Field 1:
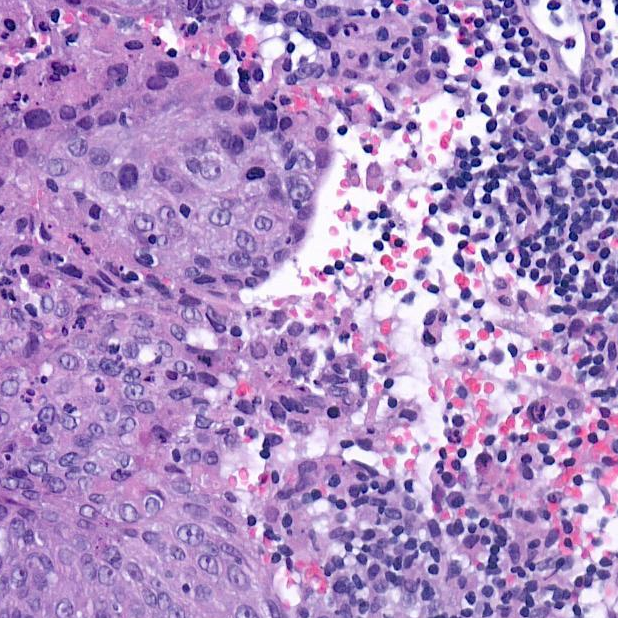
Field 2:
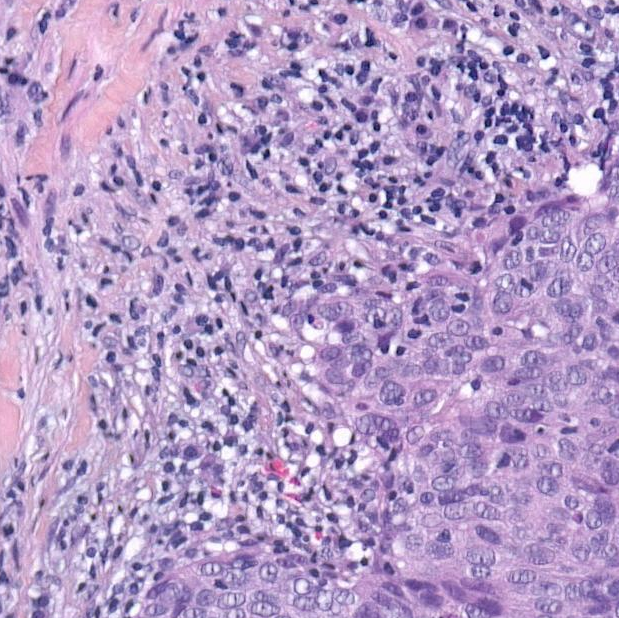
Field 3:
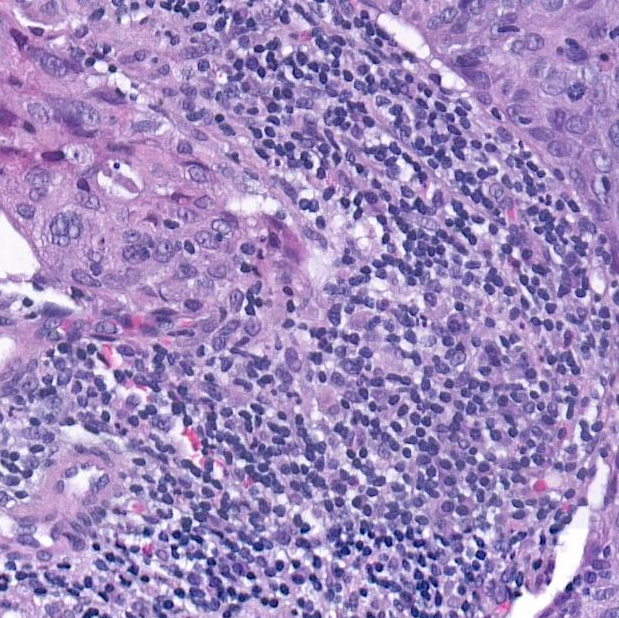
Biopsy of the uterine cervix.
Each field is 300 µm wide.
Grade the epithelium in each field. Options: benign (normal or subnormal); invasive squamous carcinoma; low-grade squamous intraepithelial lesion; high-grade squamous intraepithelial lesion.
Field 1: invasive squamous carcinoma.
Field 2: invasive squamous carcinoma.
Field 3: invasive squamous carcinoma.